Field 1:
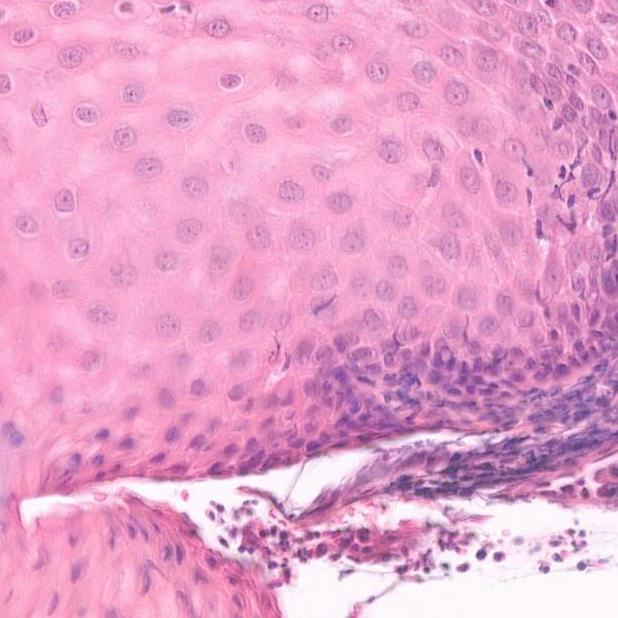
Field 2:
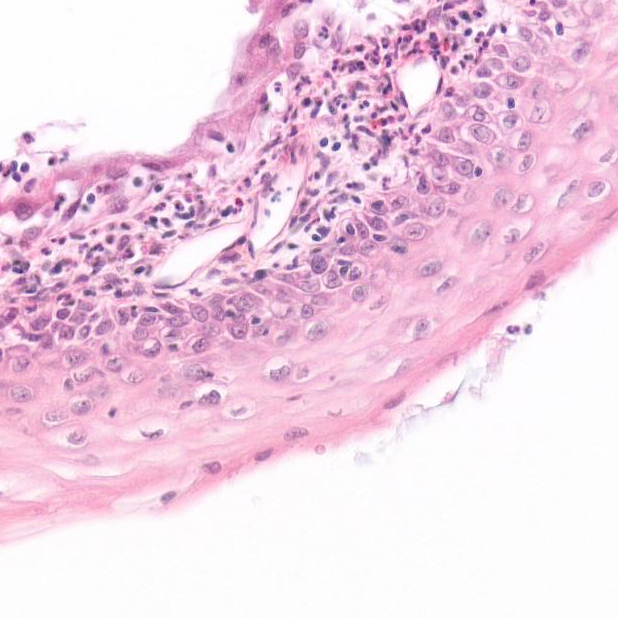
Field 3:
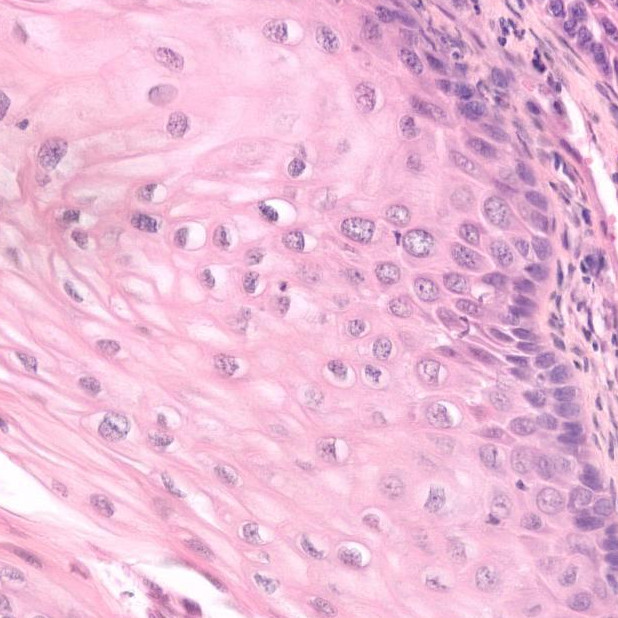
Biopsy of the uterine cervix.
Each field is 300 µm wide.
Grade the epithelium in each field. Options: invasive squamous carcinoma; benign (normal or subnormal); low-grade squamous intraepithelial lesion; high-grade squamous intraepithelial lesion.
Field 1: benign (normal or subnormal).
Field 2: benign (normal or subnormal).
Field 3: benign (normal or subnormal).